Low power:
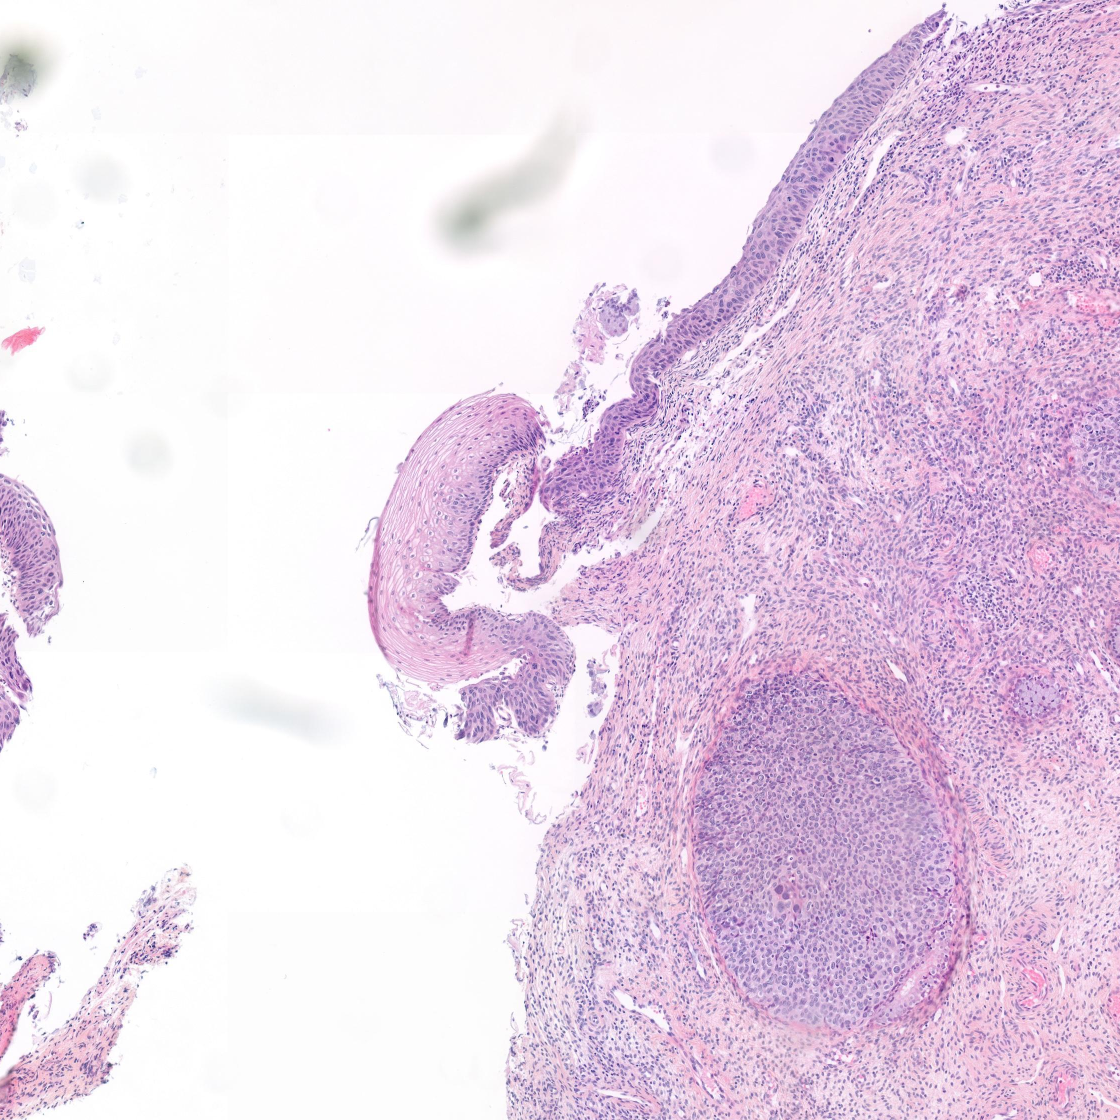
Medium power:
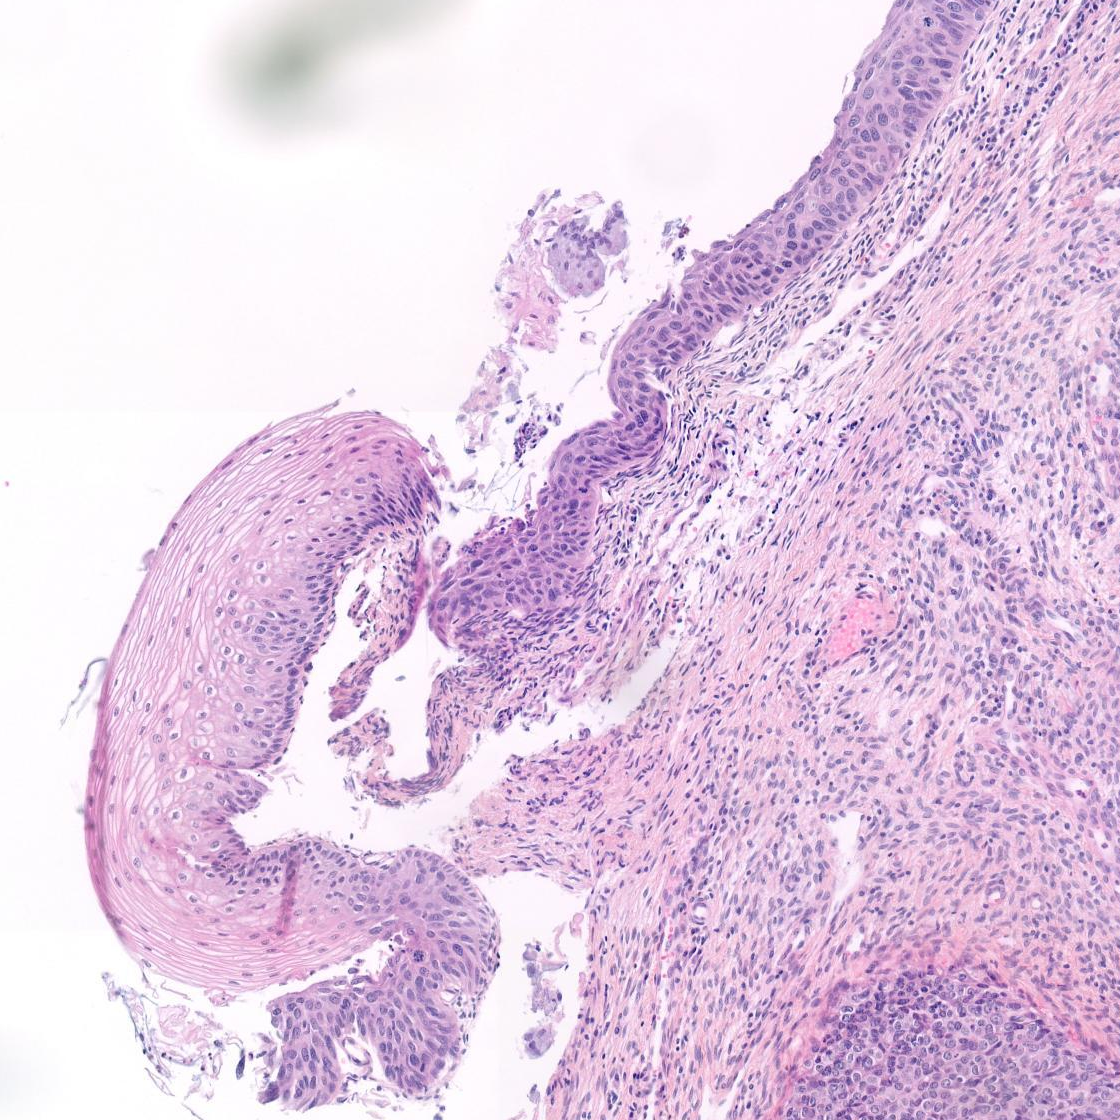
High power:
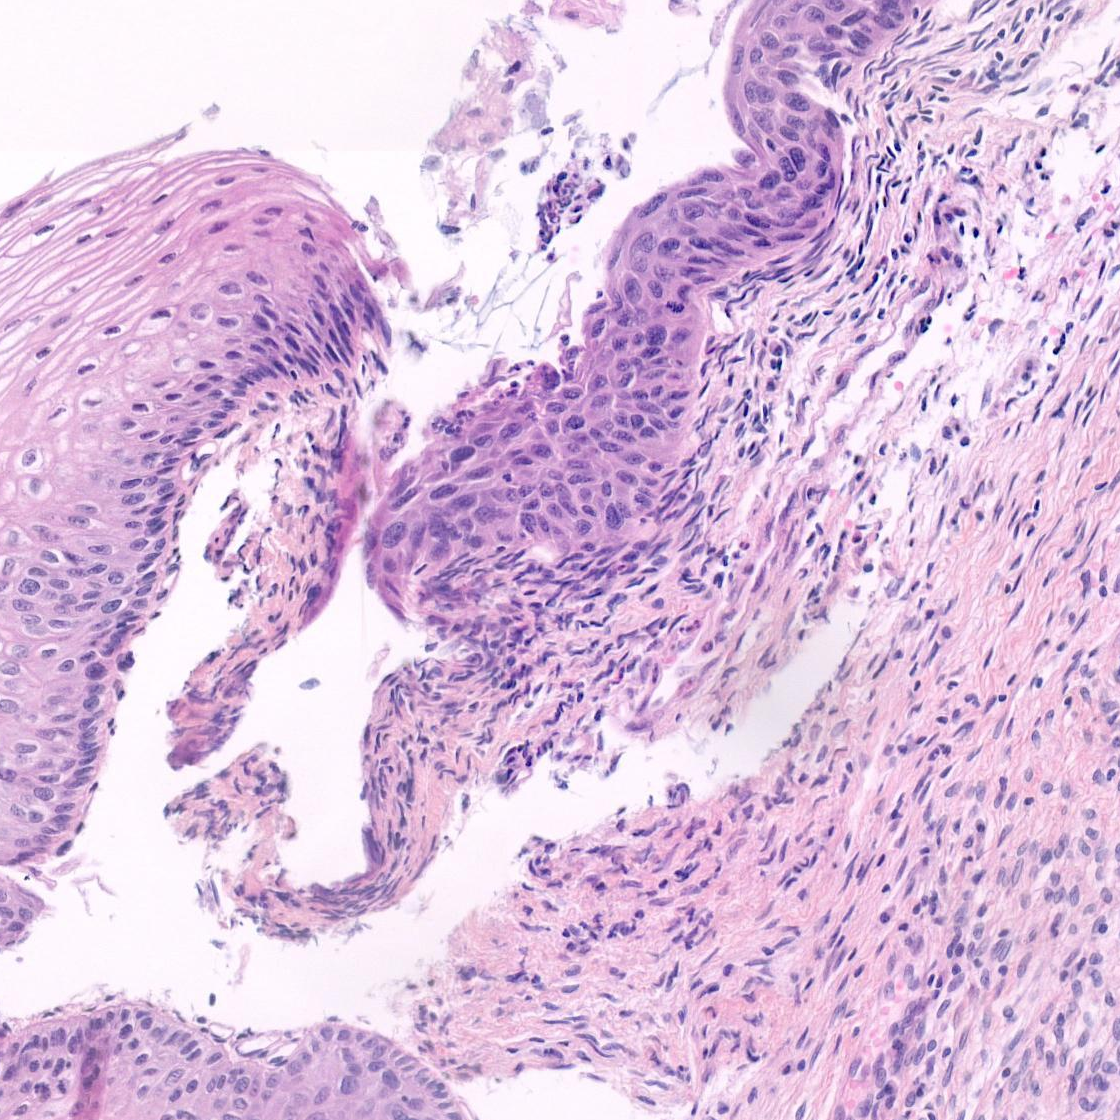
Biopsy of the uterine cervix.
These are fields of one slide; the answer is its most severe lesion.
Slide grade: high-grade squamous intraepithelial lesion.